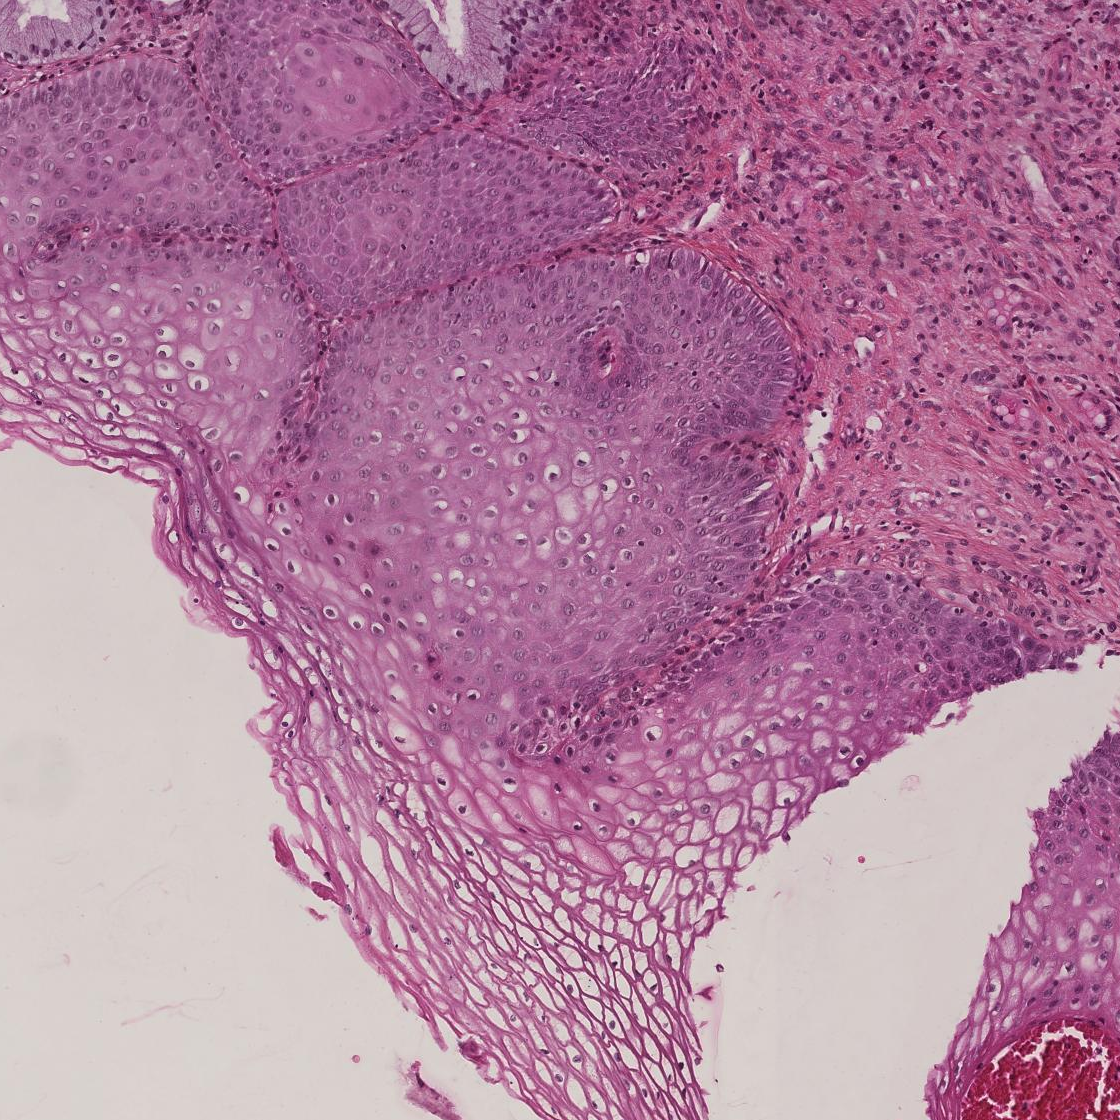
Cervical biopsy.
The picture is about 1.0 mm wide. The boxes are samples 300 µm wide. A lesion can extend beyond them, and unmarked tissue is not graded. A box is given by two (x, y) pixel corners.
Benign (normal or subnormal): (578, 477)-(909, 808)